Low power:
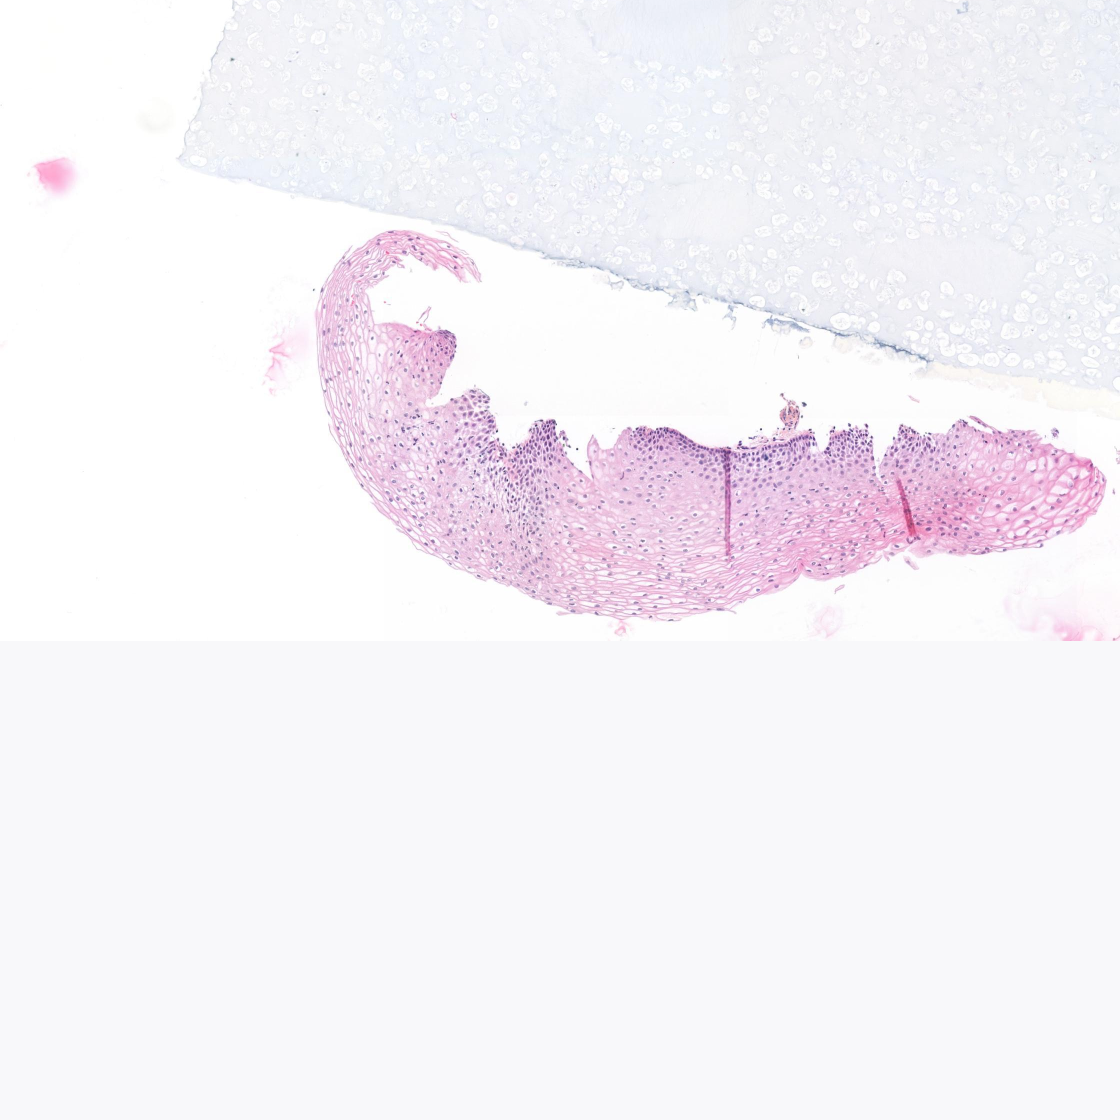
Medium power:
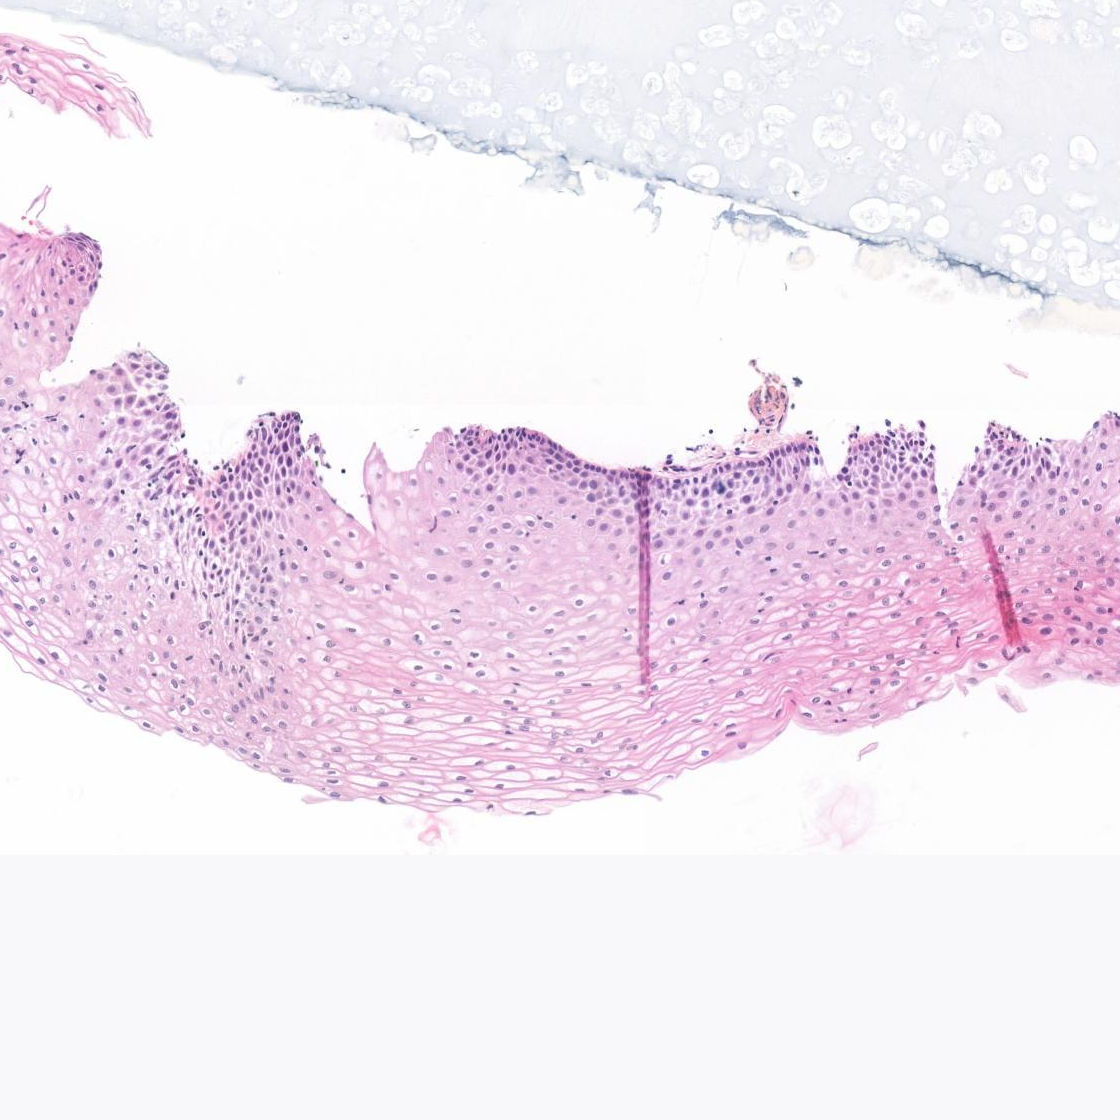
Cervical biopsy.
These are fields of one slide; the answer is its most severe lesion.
Slide grade: benign.